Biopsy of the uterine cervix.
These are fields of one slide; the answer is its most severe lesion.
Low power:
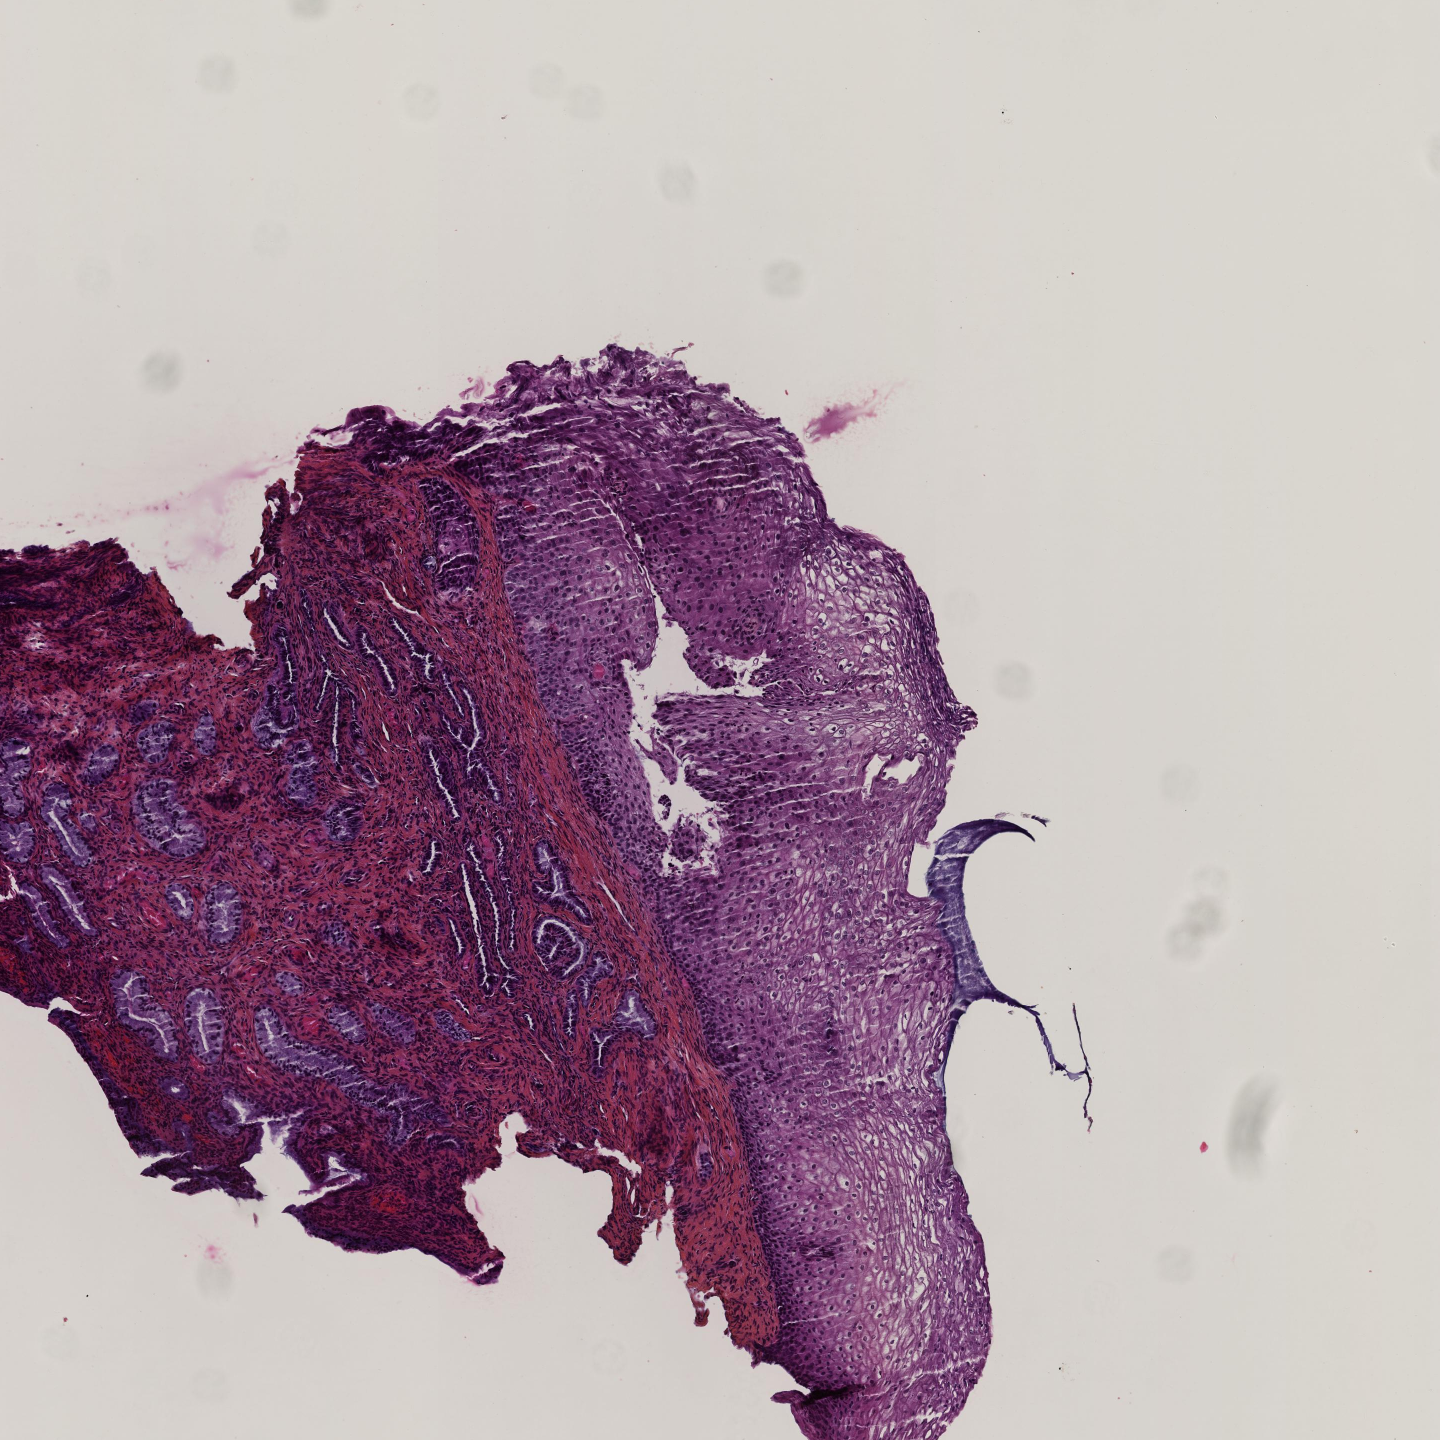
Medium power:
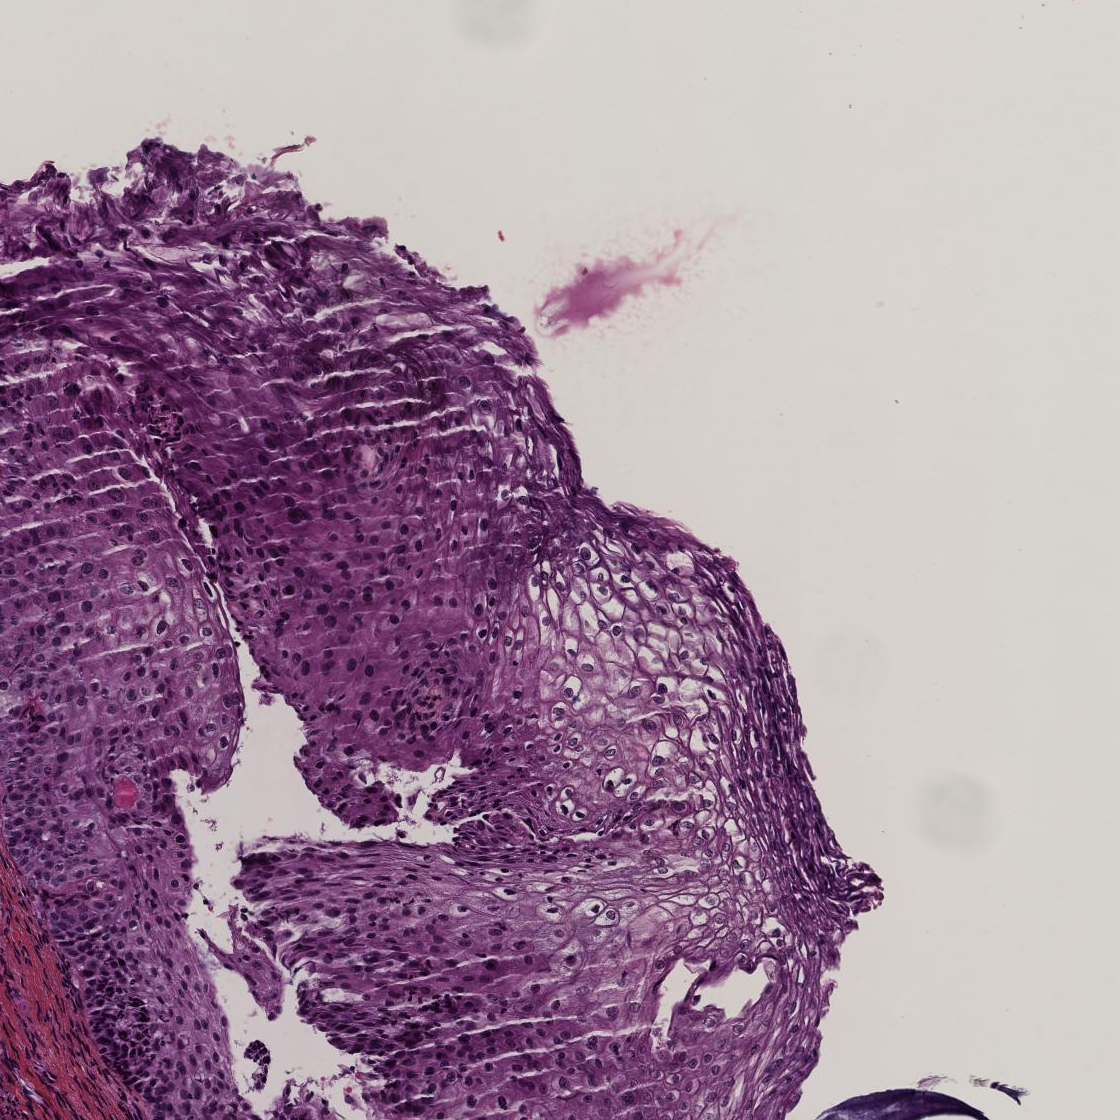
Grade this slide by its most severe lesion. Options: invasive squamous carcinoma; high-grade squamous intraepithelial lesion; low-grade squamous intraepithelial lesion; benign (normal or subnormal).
Low-grade squamous intraepithelial lesion.